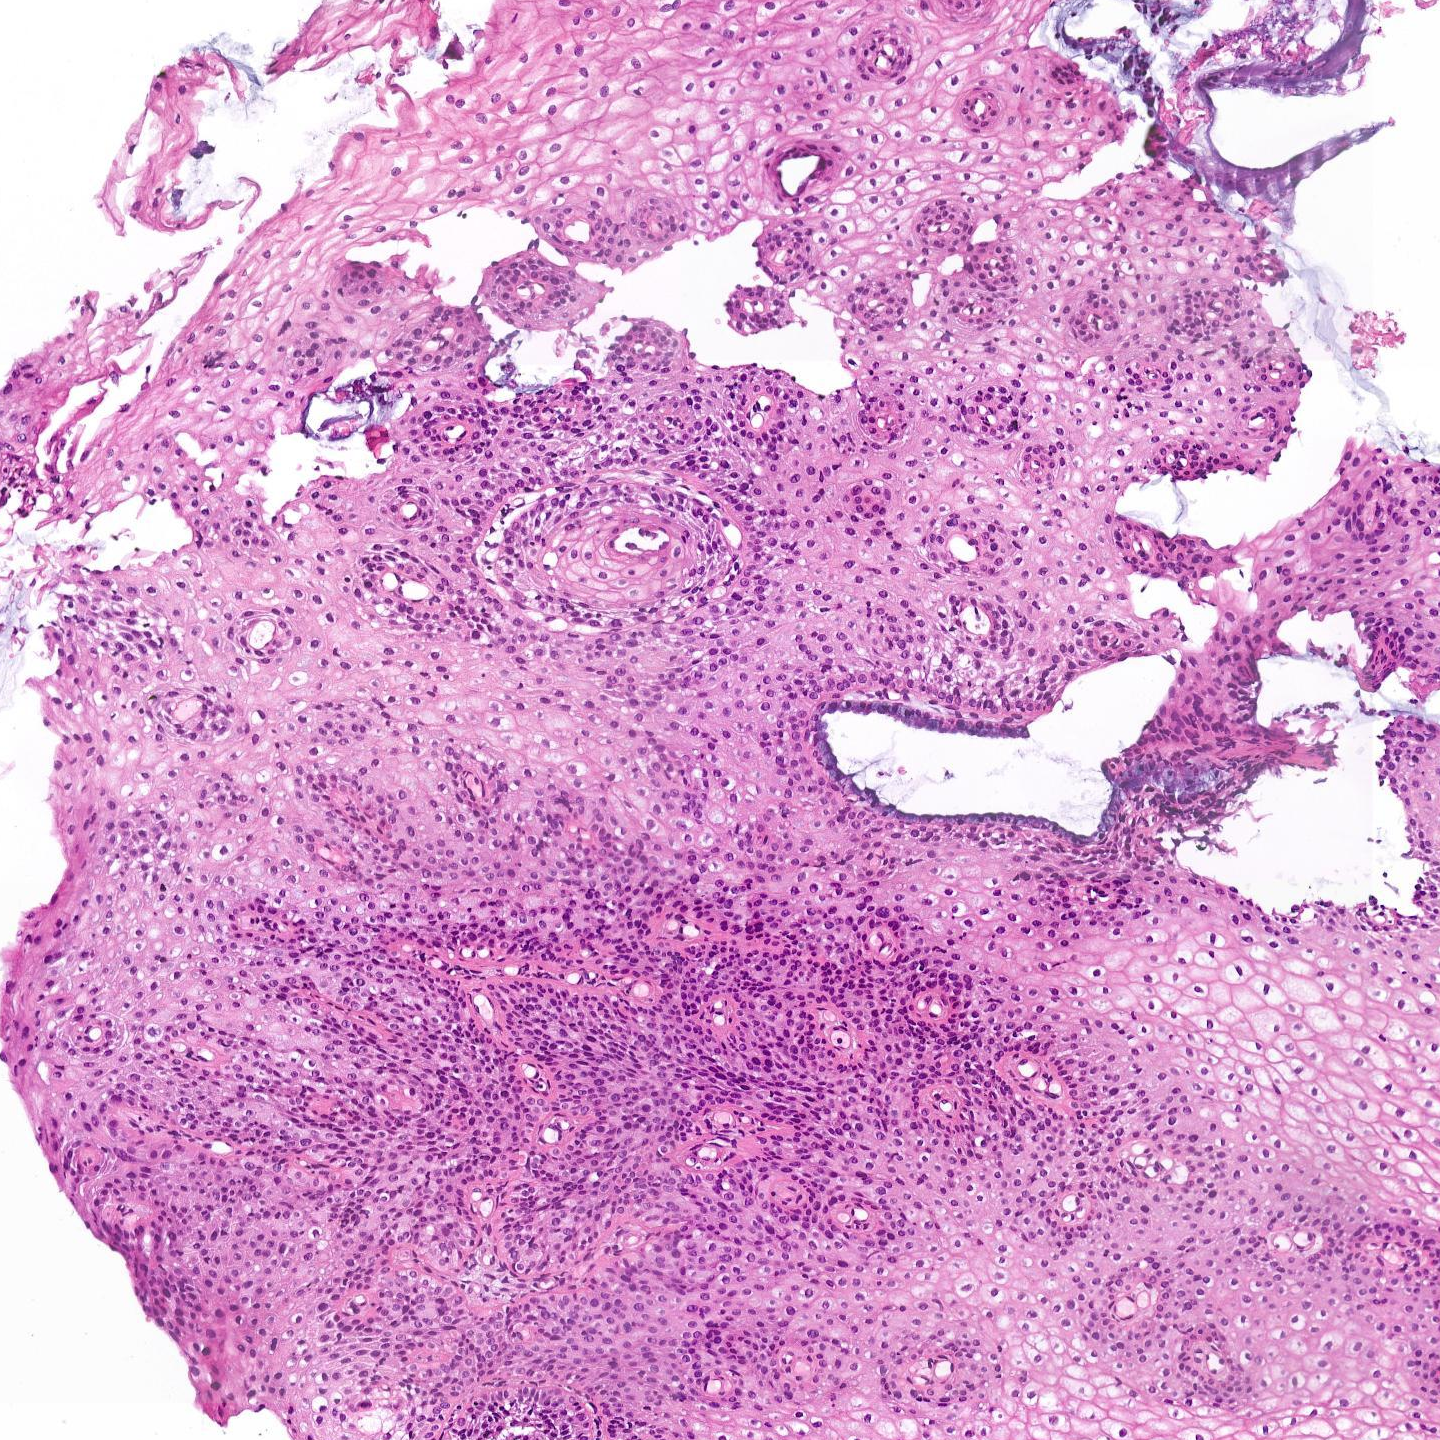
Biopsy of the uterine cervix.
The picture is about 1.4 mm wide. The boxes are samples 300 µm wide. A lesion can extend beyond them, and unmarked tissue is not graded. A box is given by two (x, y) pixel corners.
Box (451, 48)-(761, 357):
Benign (normal or subnormal).
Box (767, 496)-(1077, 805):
Benign (normal or subnormal).
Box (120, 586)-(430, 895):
Benign (normal or subnormal).
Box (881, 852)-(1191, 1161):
Benign (normal or subnormal).